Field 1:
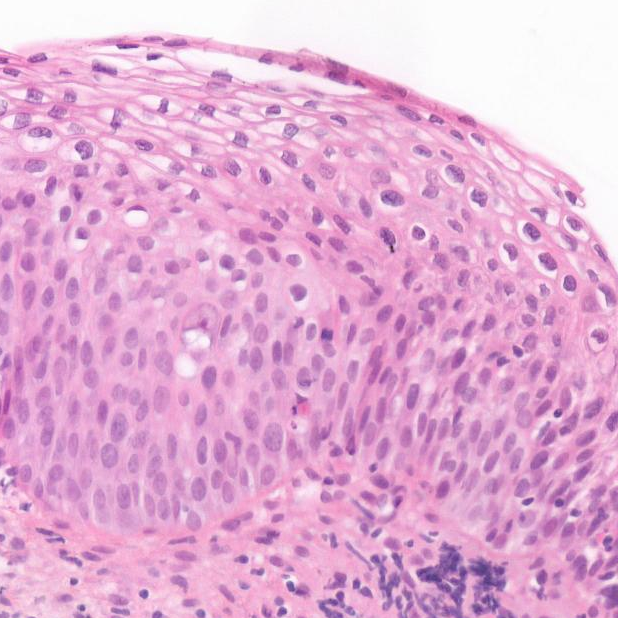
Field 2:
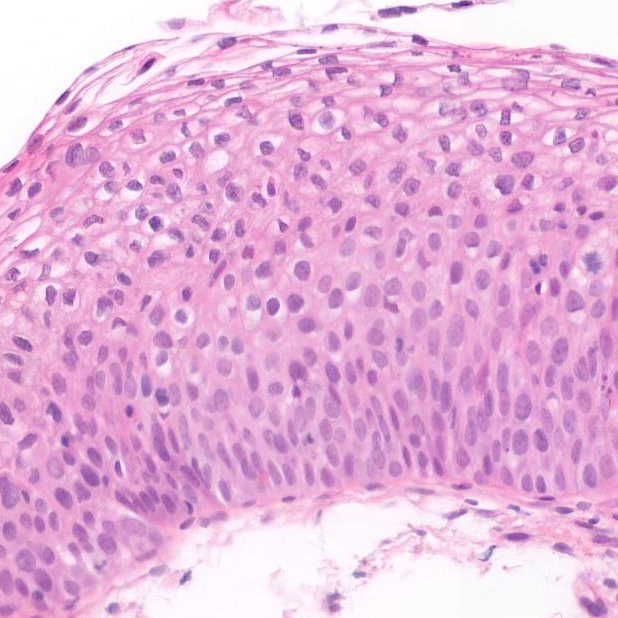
Cervical biopsy.
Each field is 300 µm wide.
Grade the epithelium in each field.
Field 1: HSIL (high-grade squamous intraepithelial lesion).
Field 2: HSIL (high-grade squamous intraepithelial lesion).